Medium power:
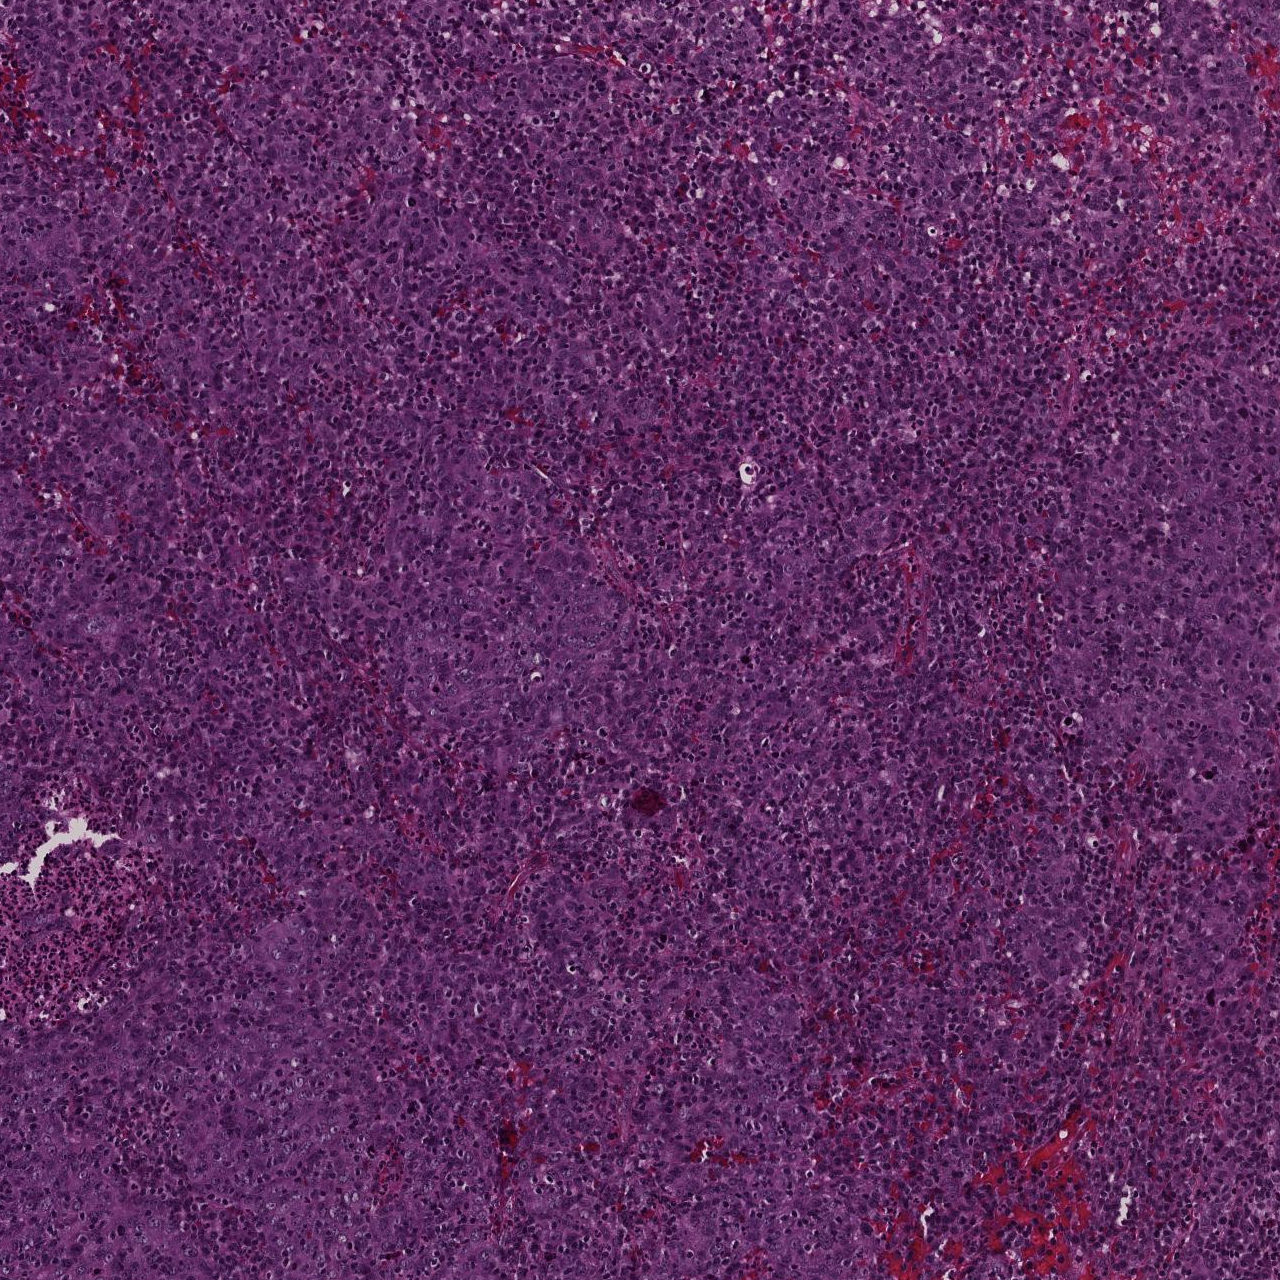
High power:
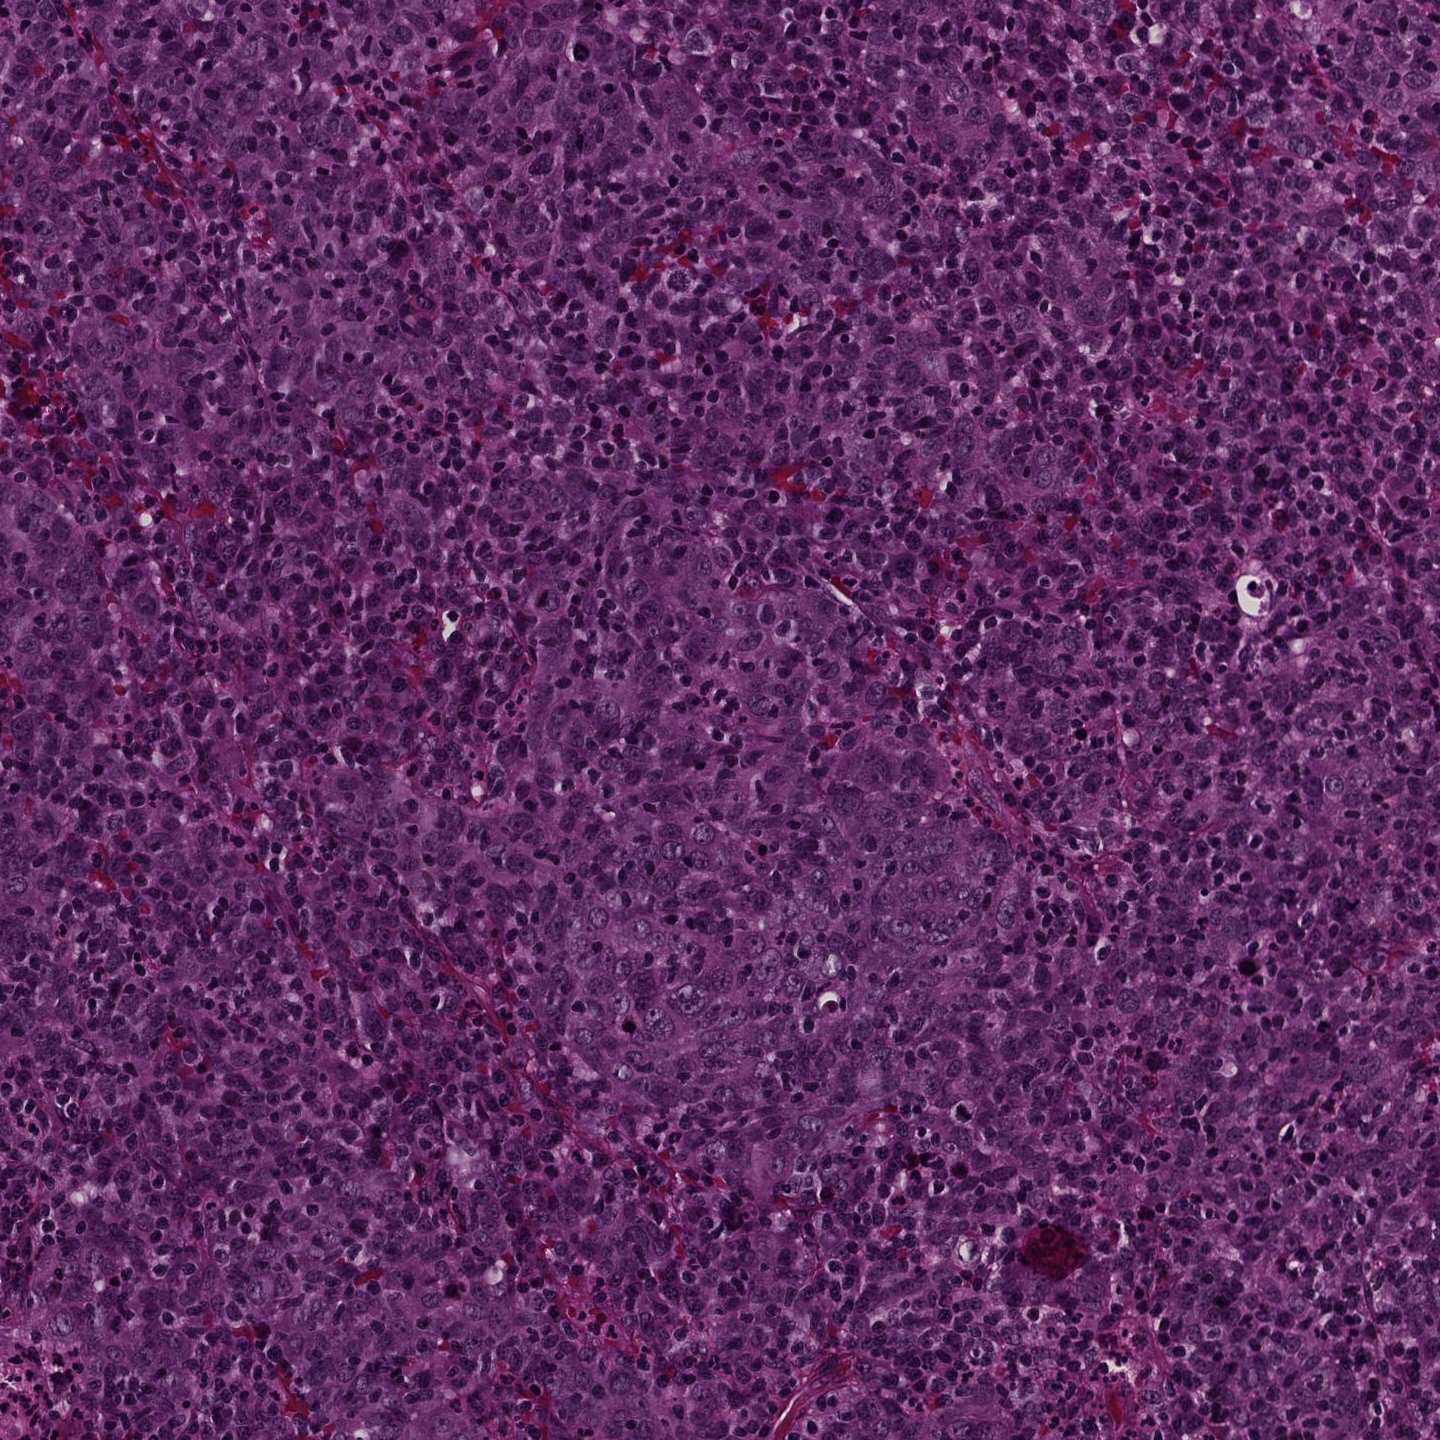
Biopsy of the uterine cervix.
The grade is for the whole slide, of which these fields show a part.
Slide grade: invasive cancer (squamous carcinoma).